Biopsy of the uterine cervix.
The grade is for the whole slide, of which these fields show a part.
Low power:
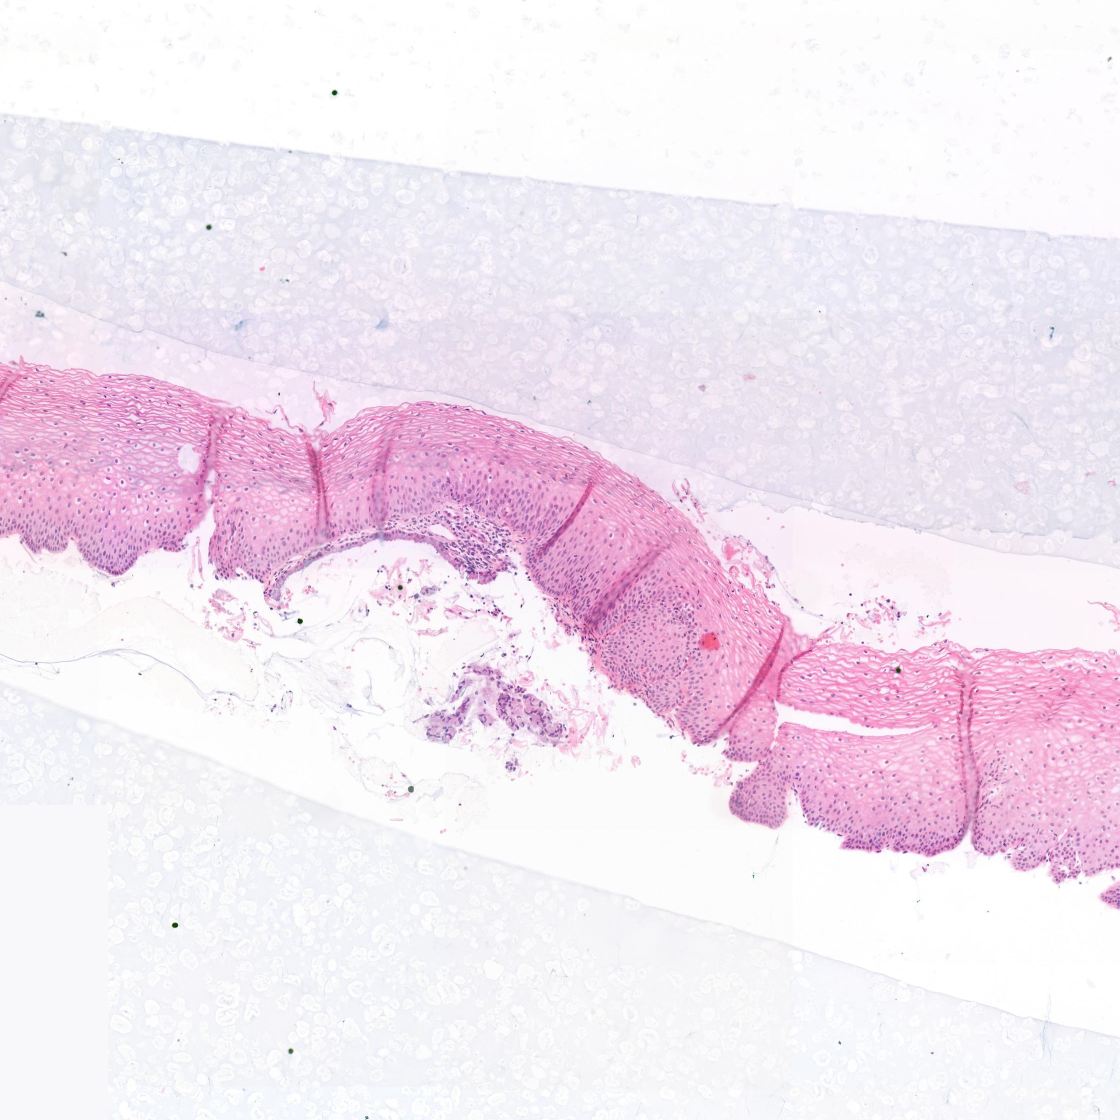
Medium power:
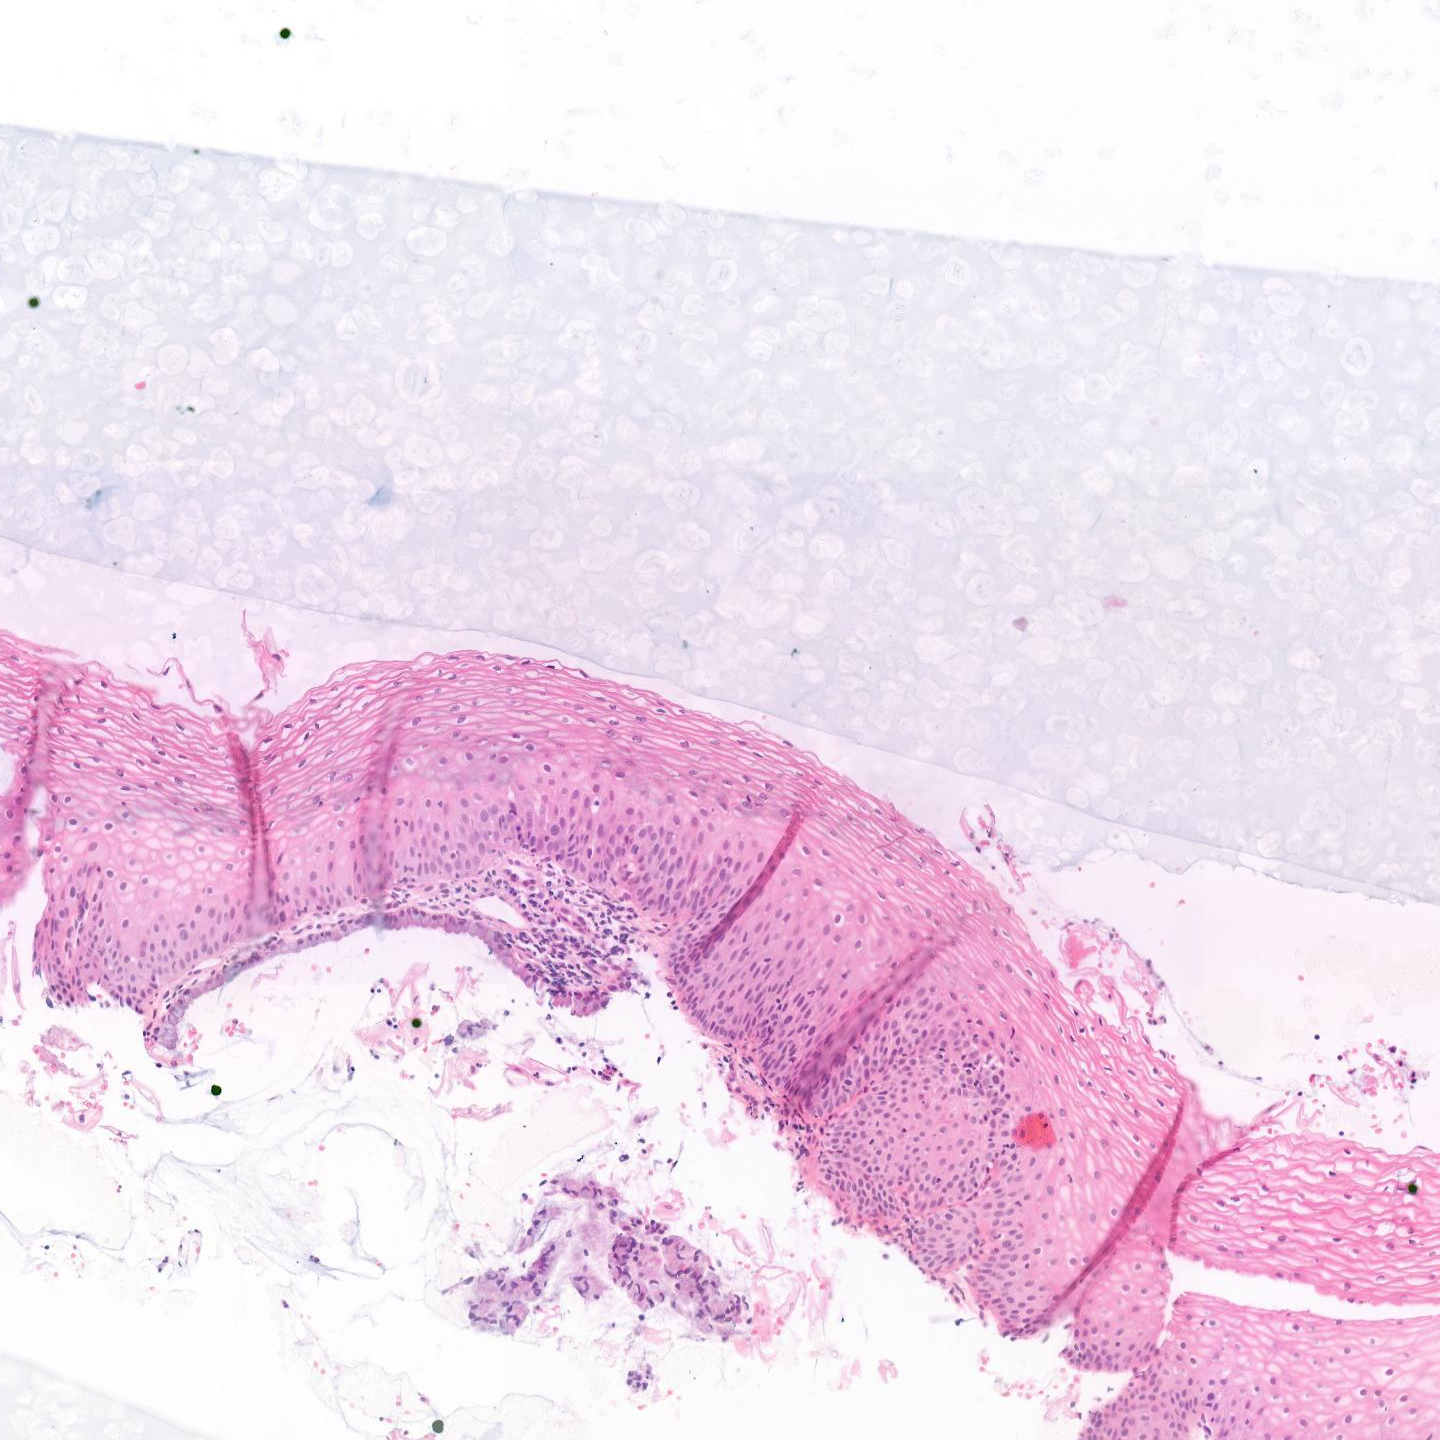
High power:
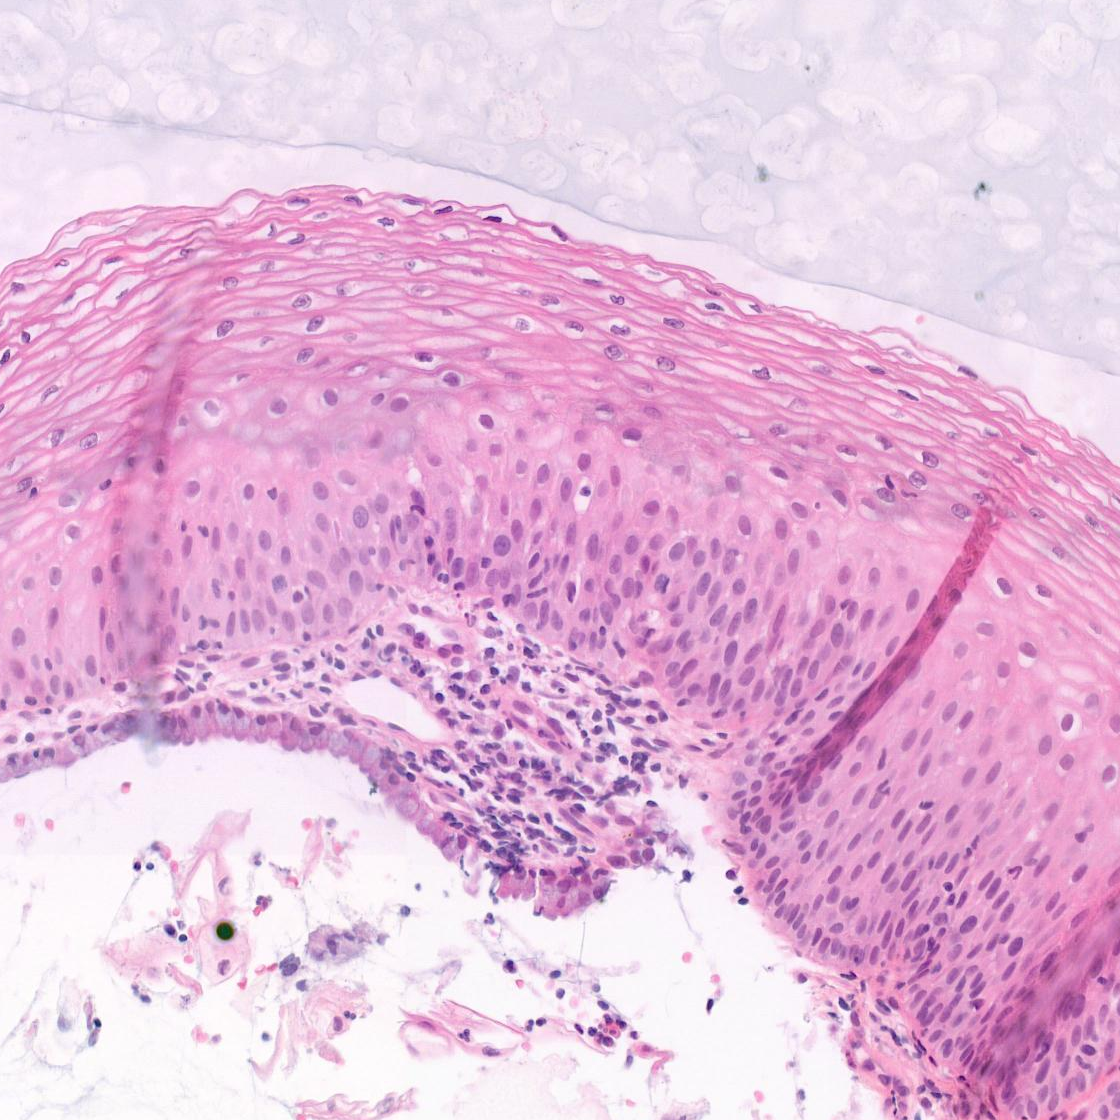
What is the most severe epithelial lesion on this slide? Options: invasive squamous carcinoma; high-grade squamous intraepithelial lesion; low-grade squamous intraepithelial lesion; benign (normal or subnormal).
Benign (normal or subnormal).